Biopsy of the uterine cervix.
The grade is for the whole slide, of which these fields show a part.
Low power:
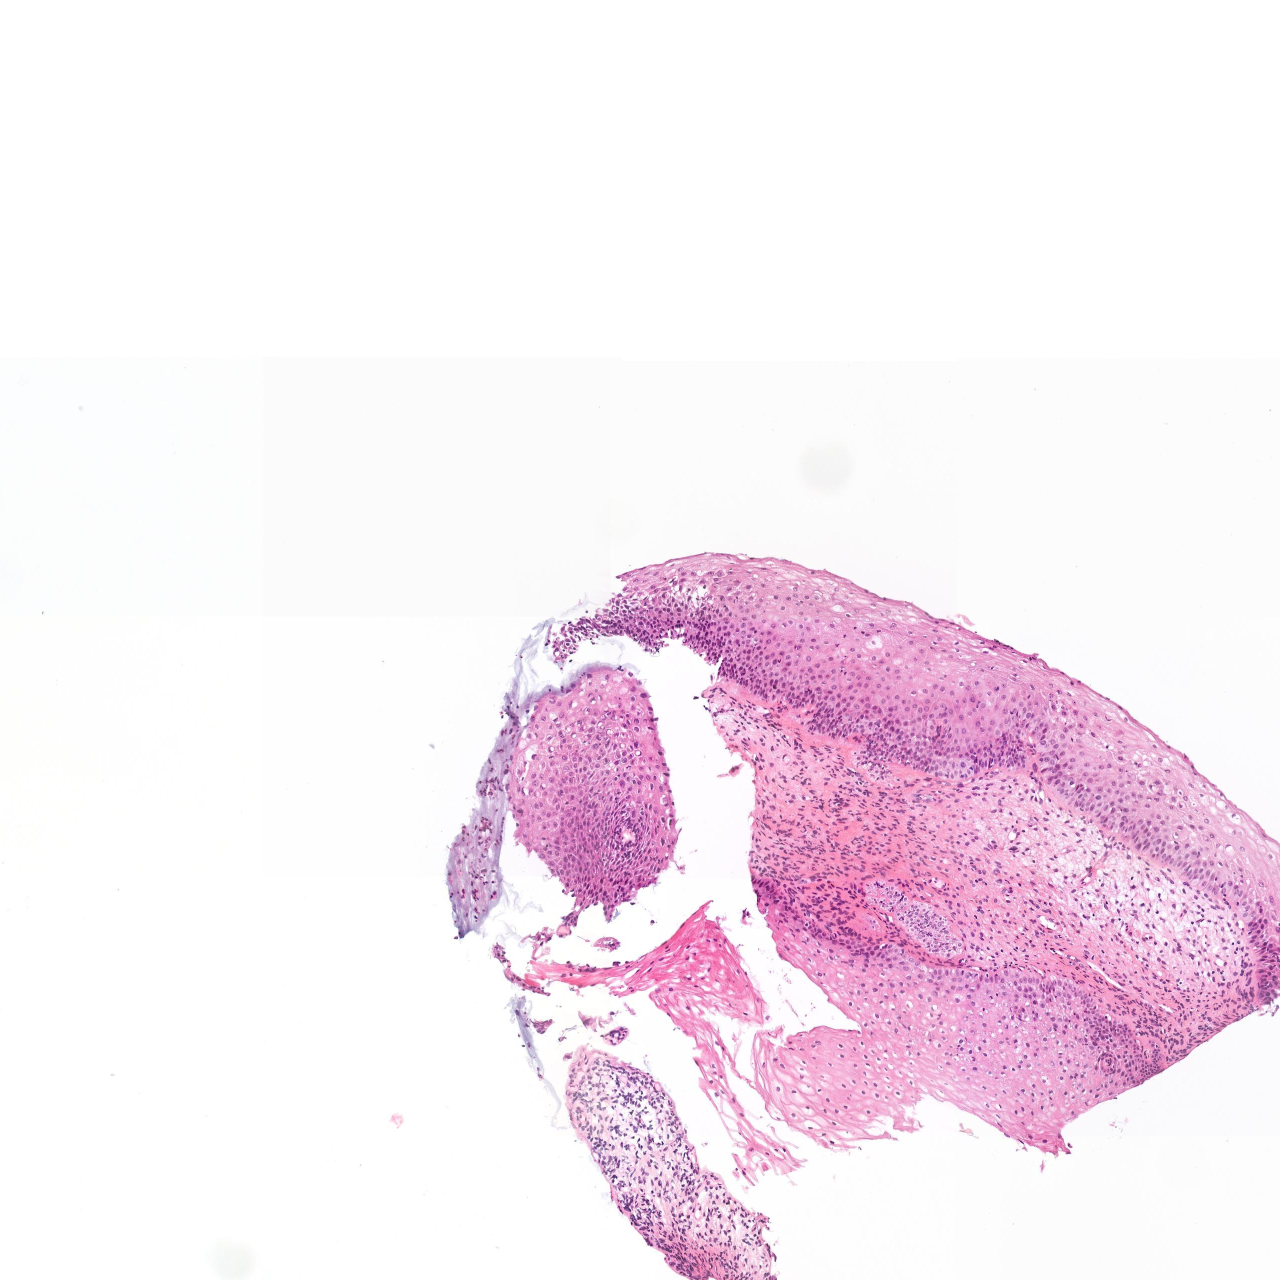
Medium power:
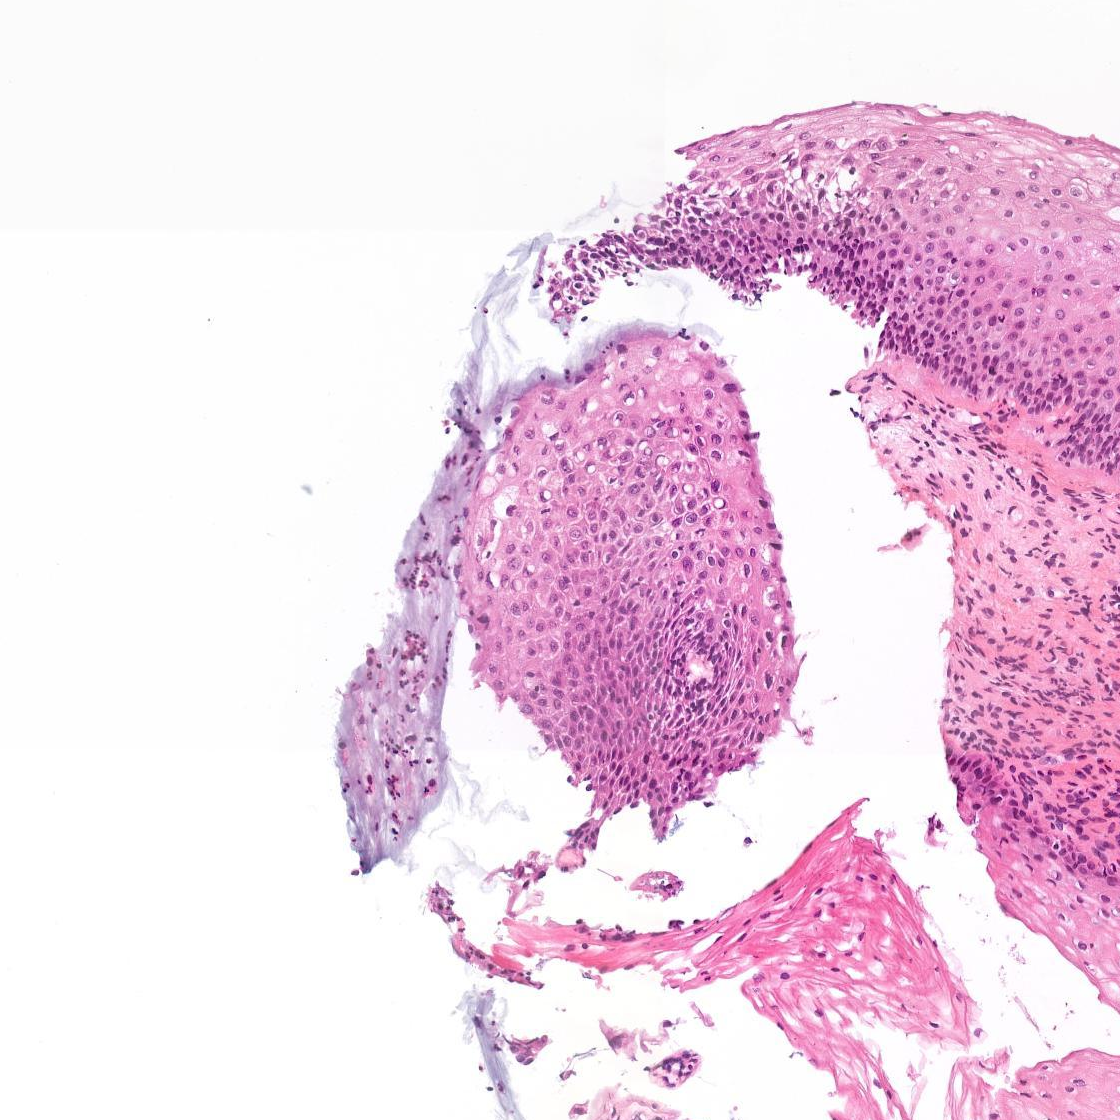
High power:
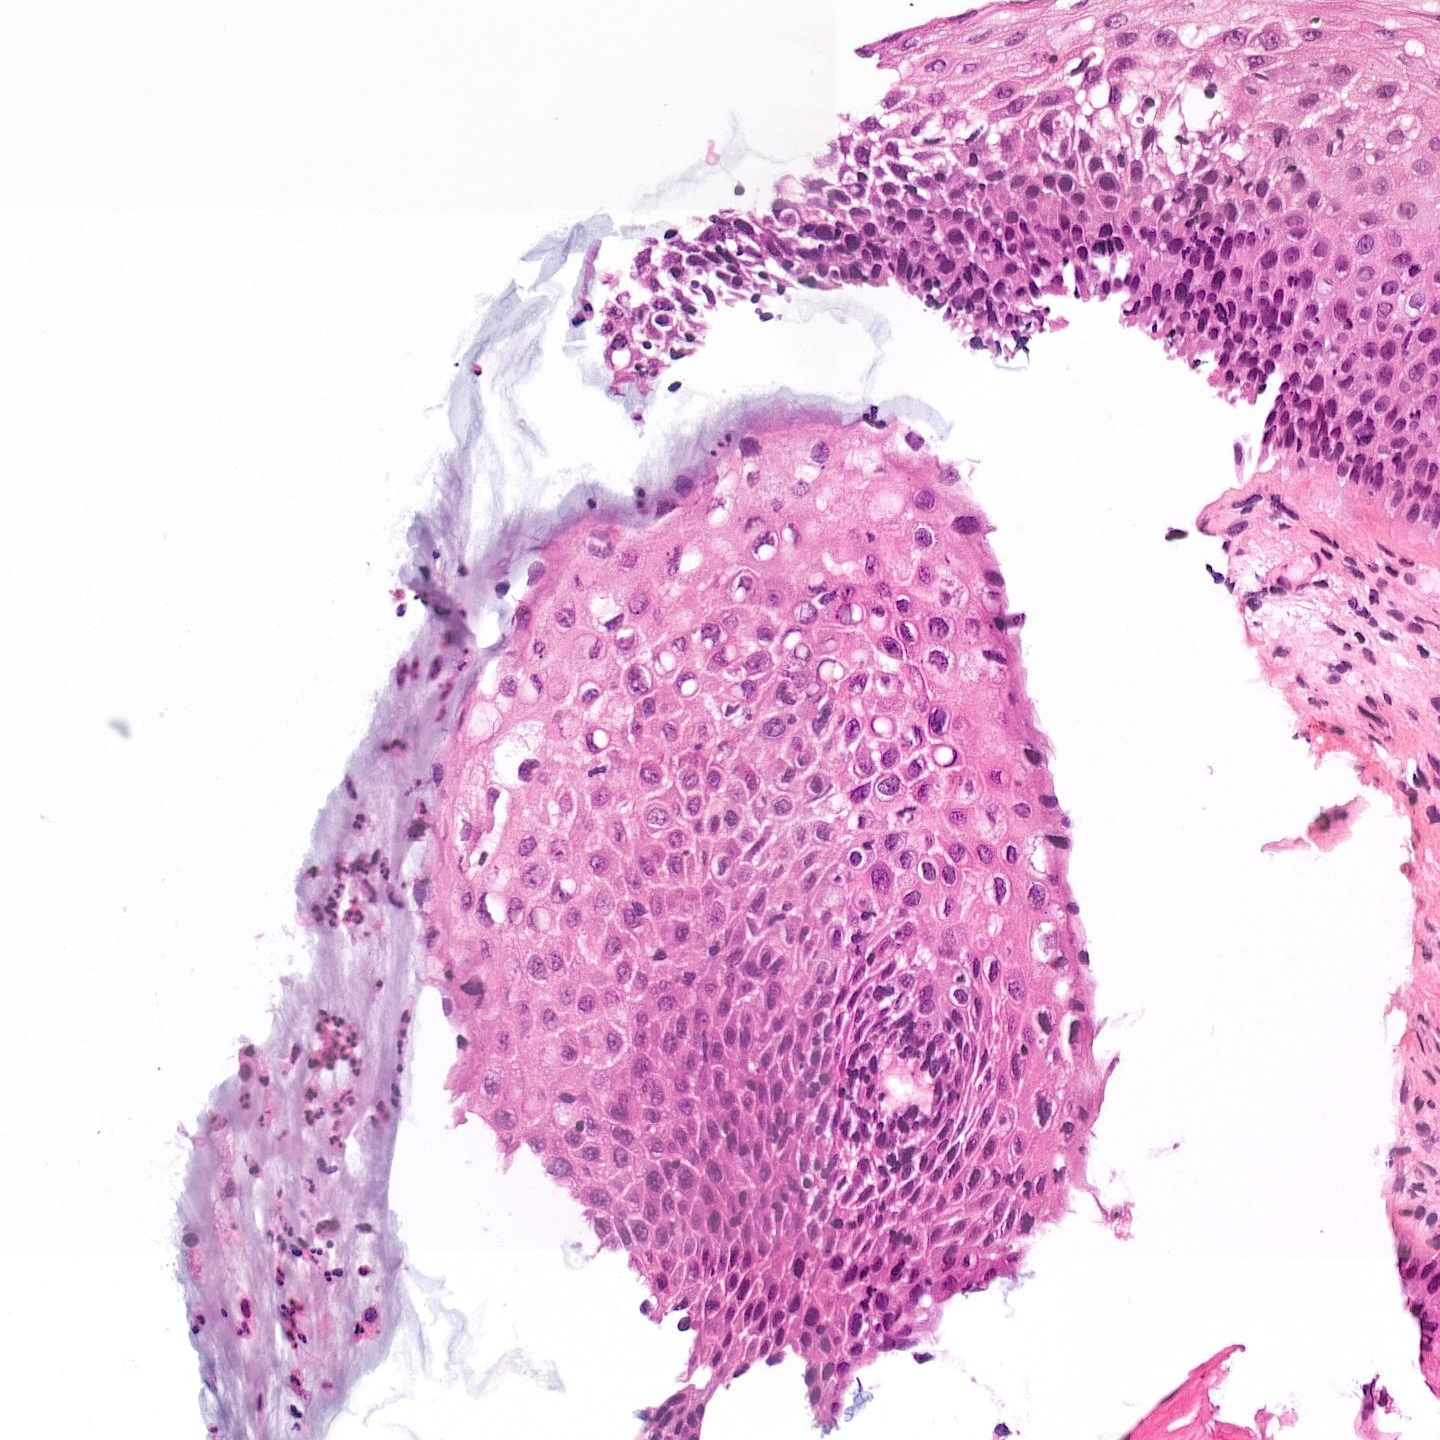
Low-grade squamous intraepithelial lesion.